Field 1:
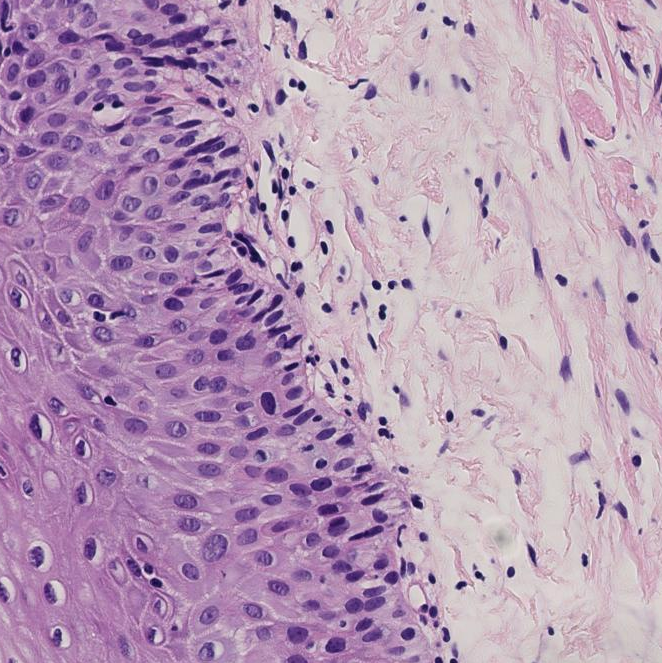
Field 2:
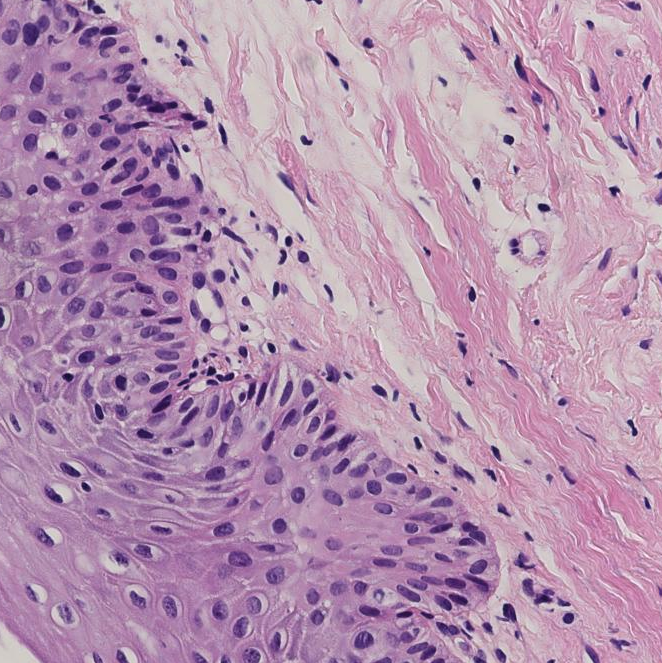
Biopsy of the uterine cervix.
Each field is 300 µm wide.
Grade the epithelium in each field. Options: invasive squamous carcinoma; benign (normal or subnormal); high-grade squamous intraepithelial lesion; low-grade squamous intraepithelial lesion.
Field 1: benign (normal or subnormal).
Field 2: benign (normal or subnormal).